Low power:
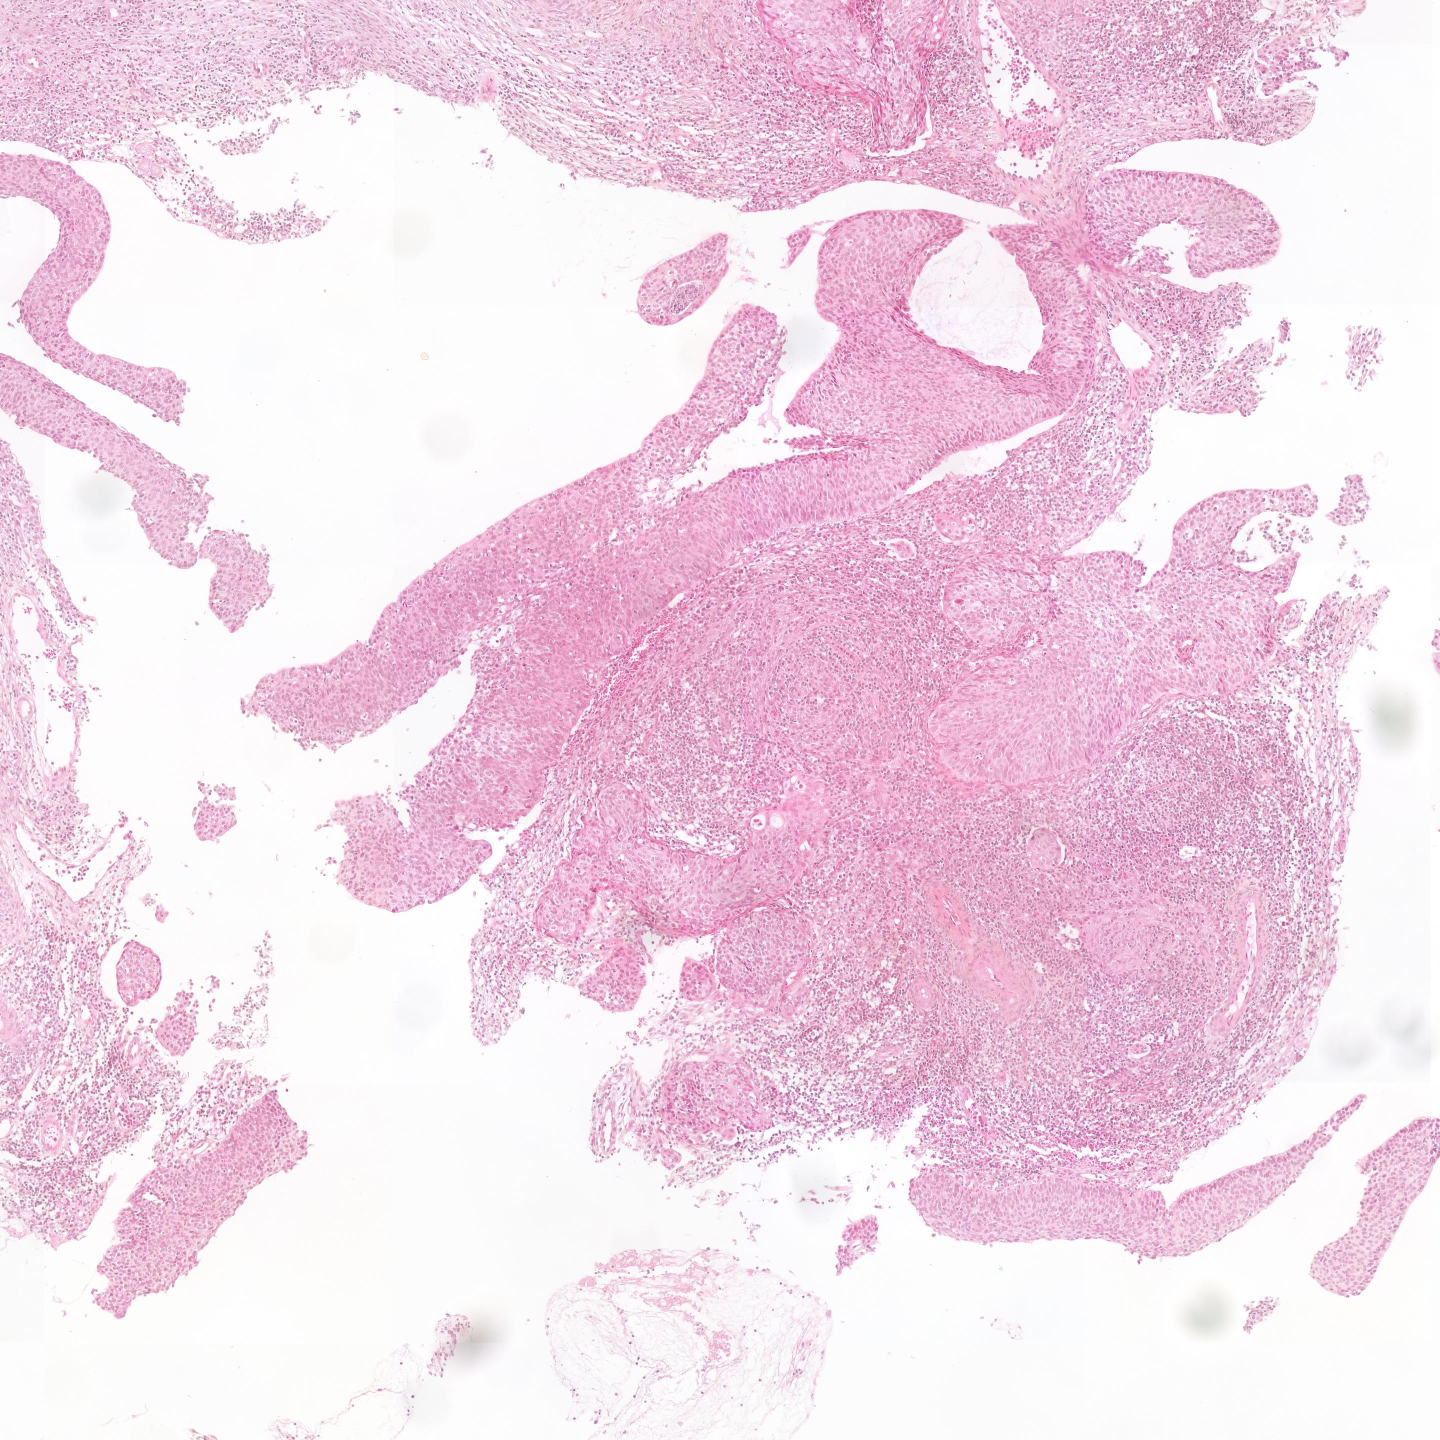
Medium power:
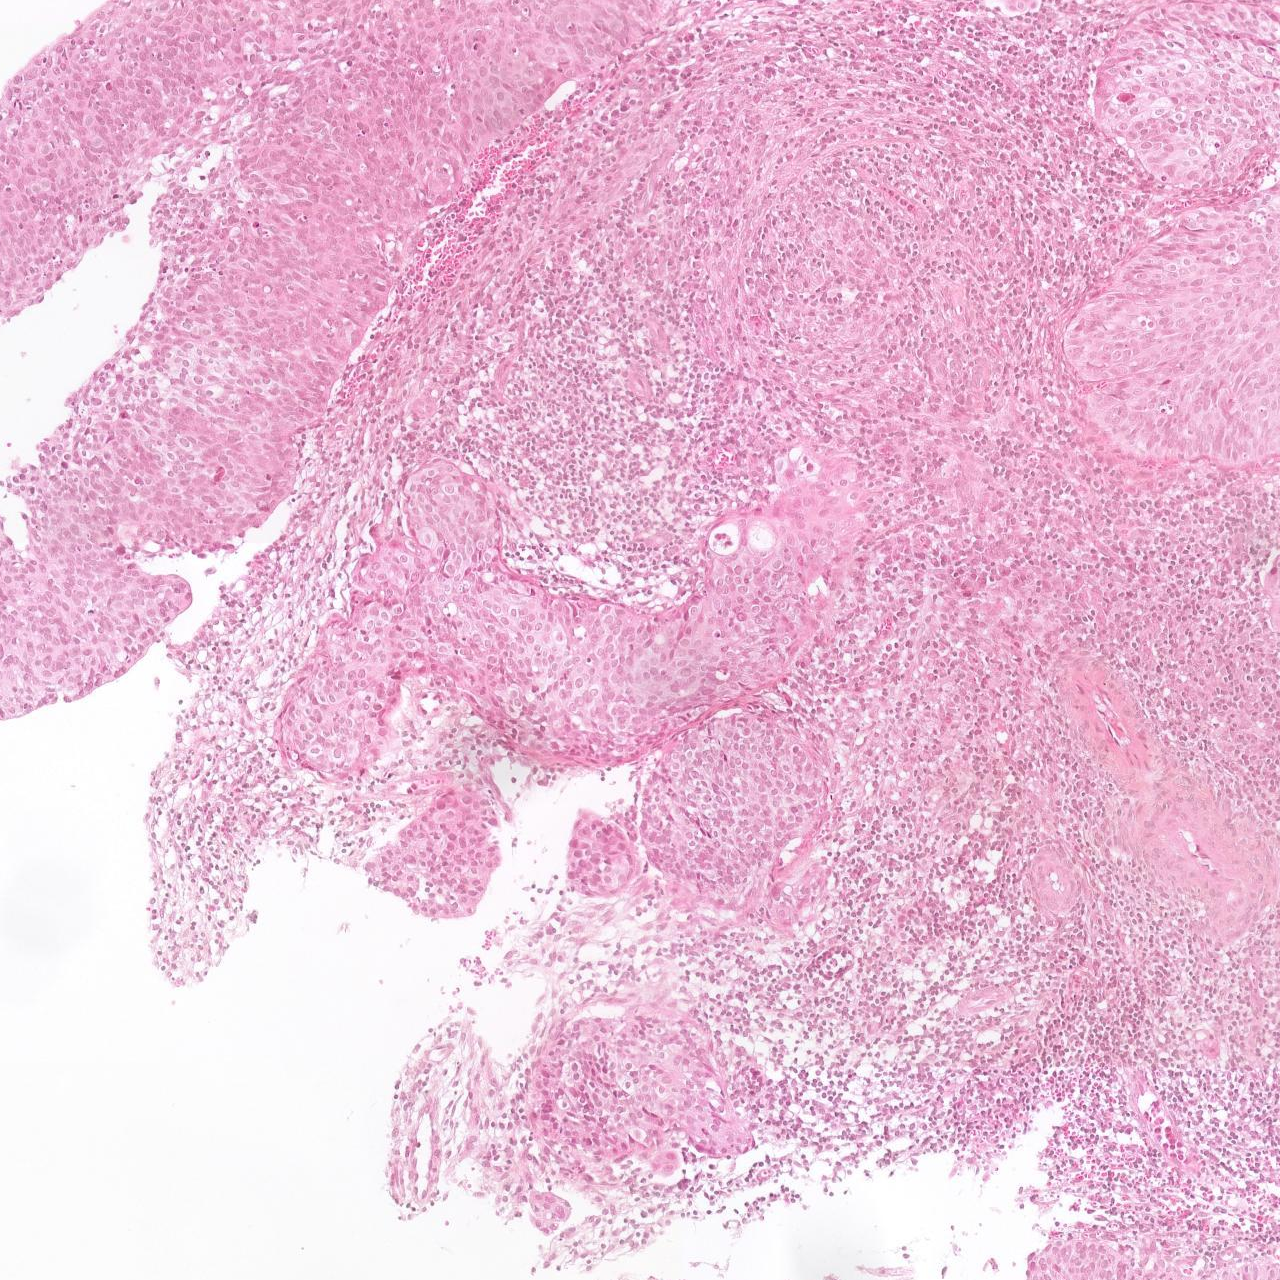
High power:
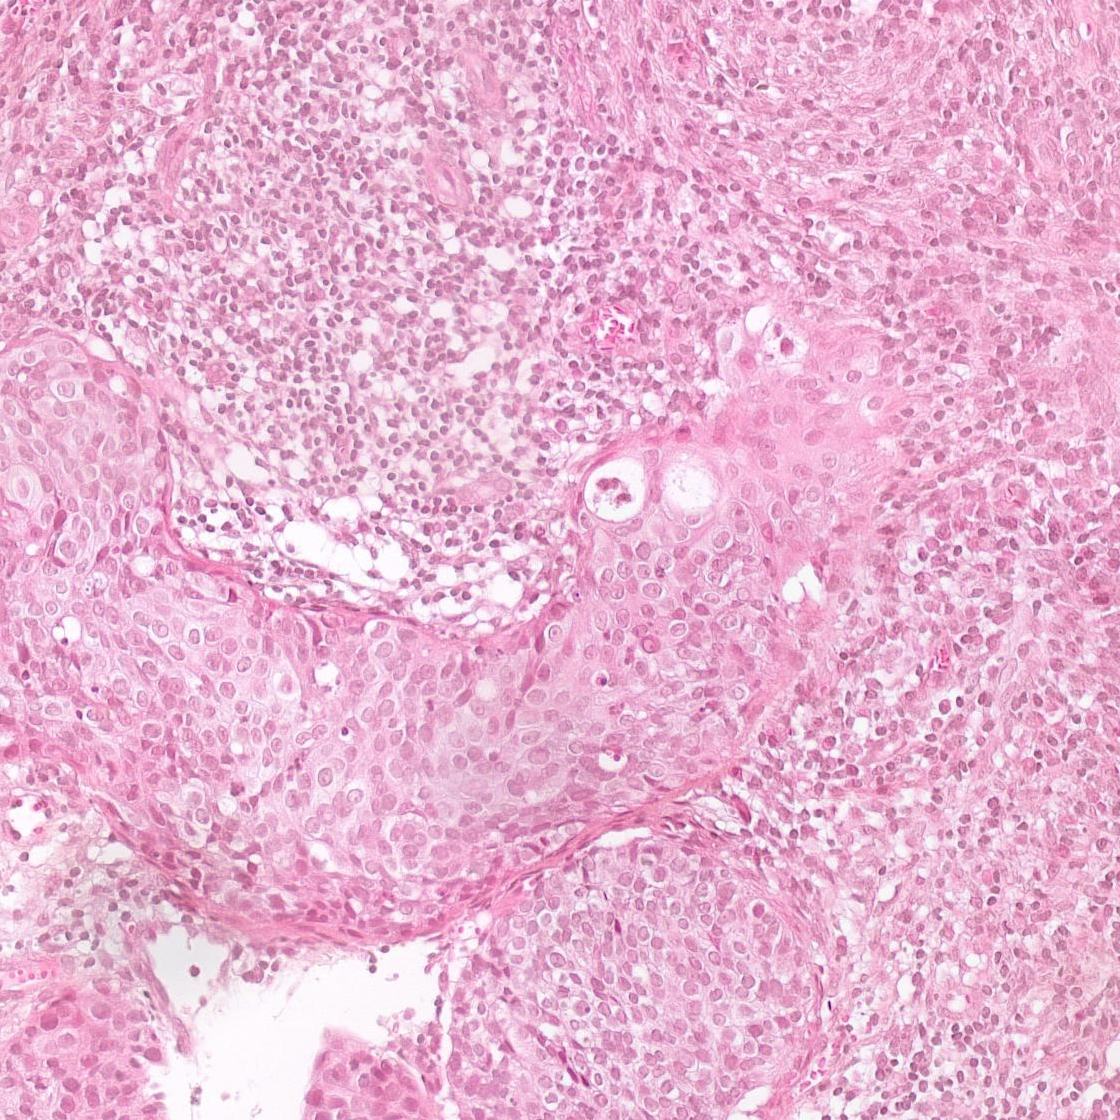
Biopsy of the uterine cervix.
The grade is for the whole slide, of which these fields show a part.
Most severe finding on the slide: invasive cancer (squamous carcinoma).